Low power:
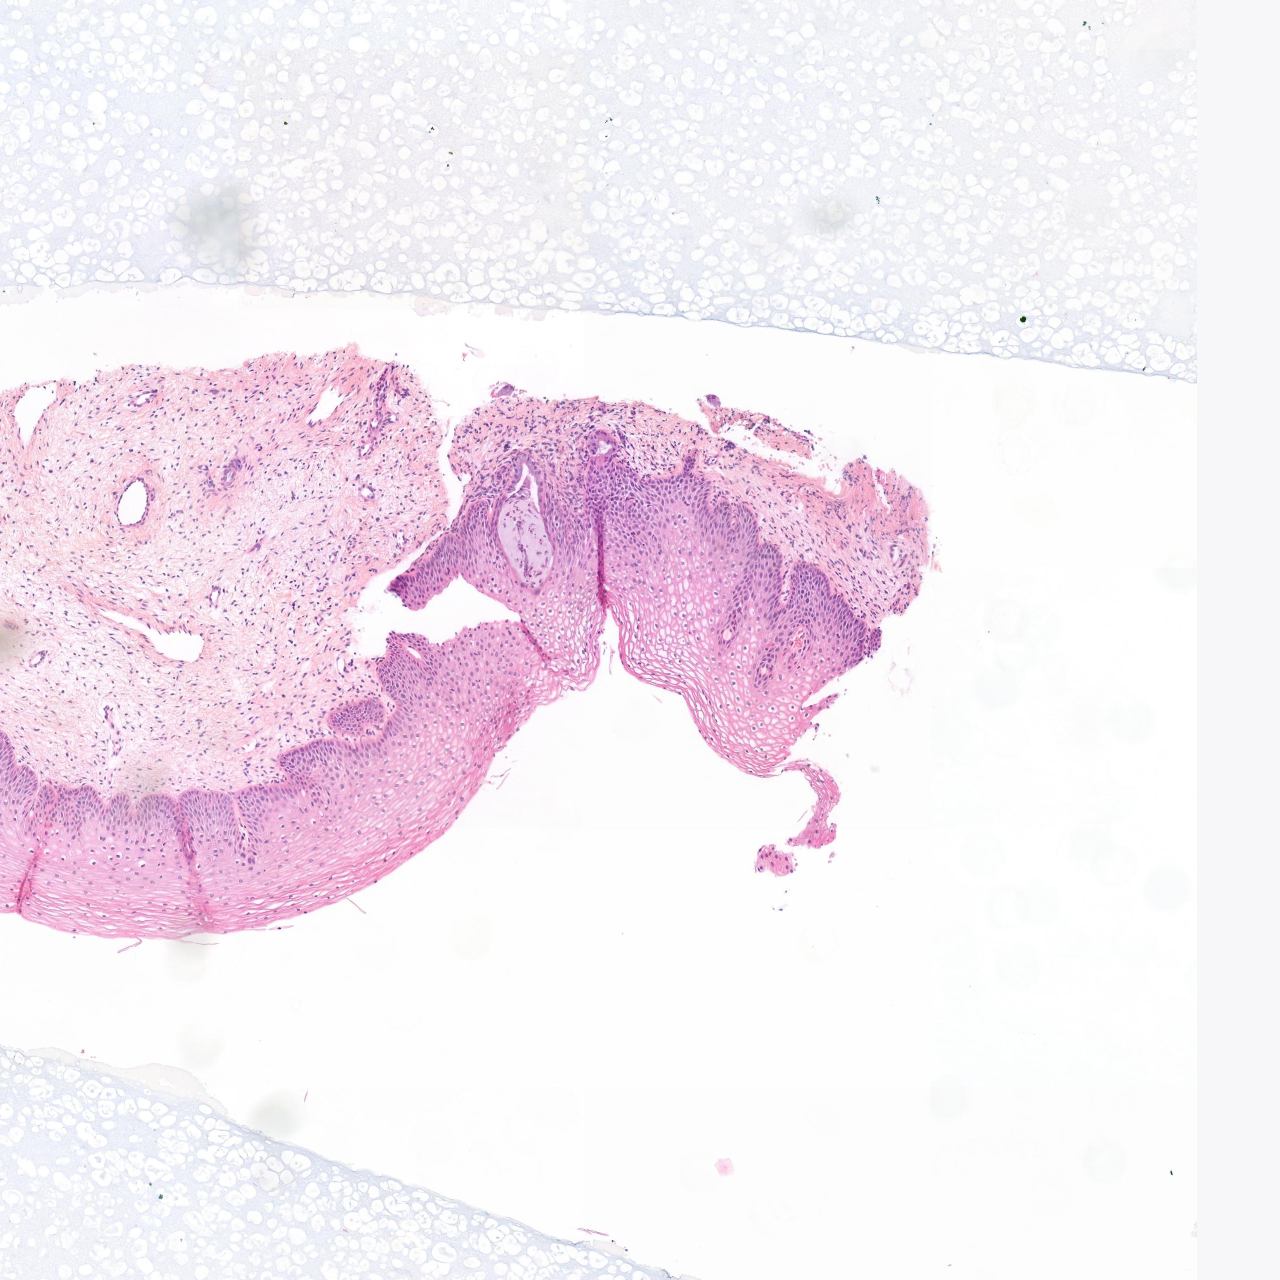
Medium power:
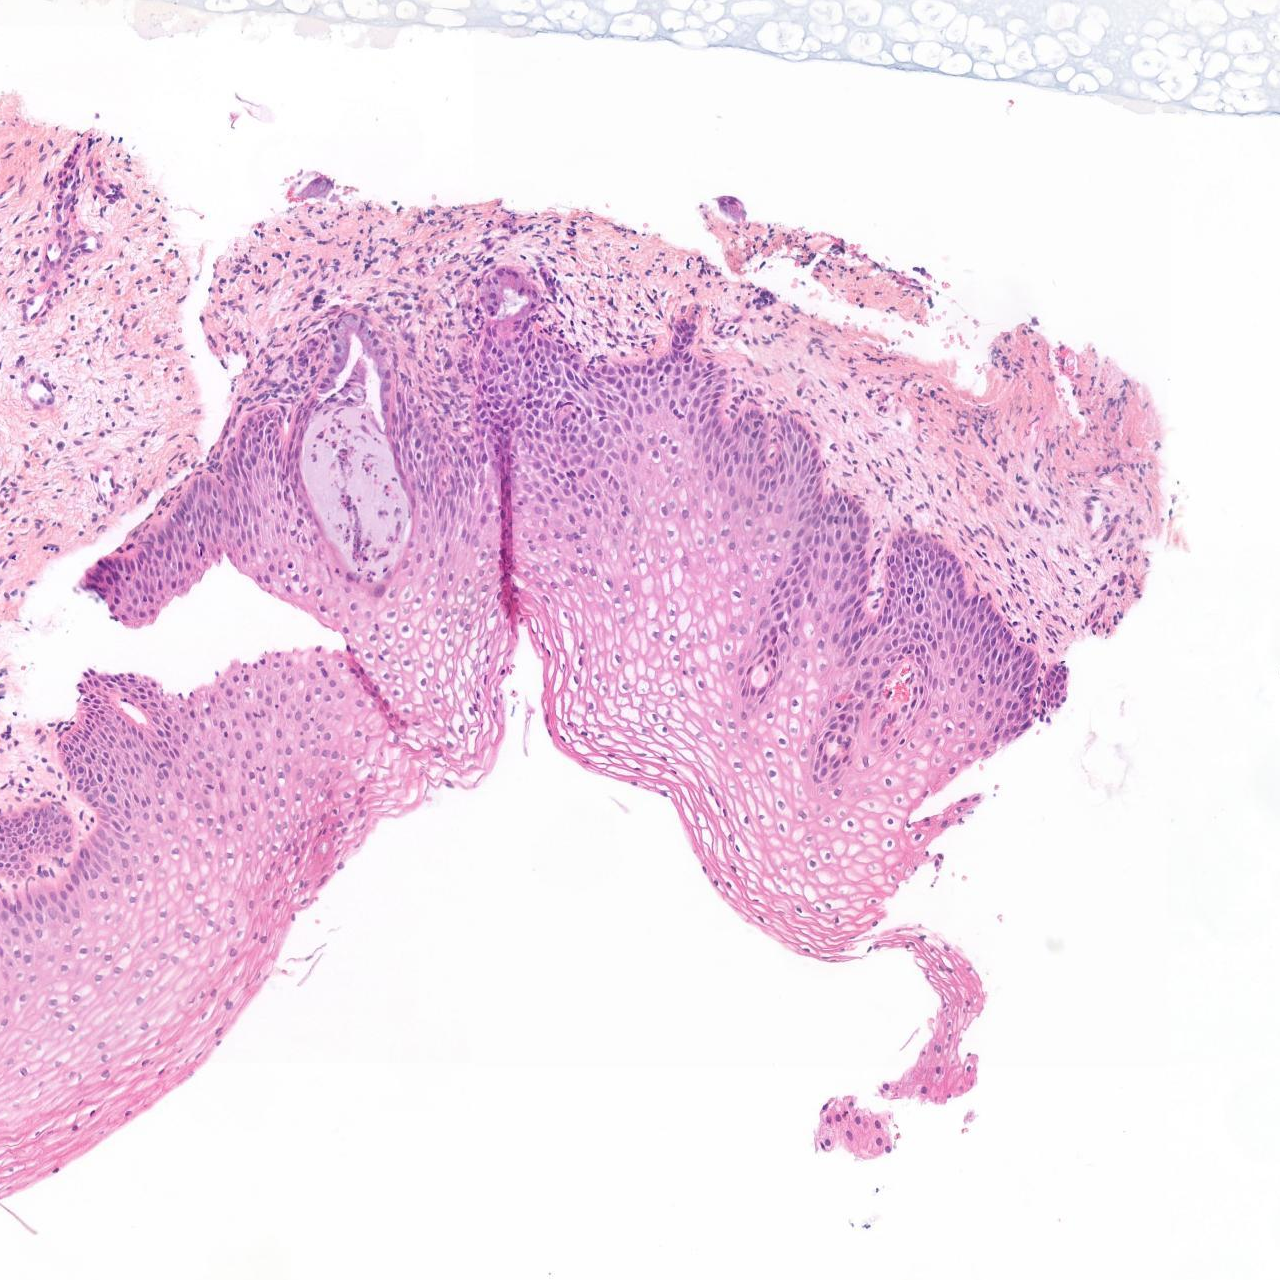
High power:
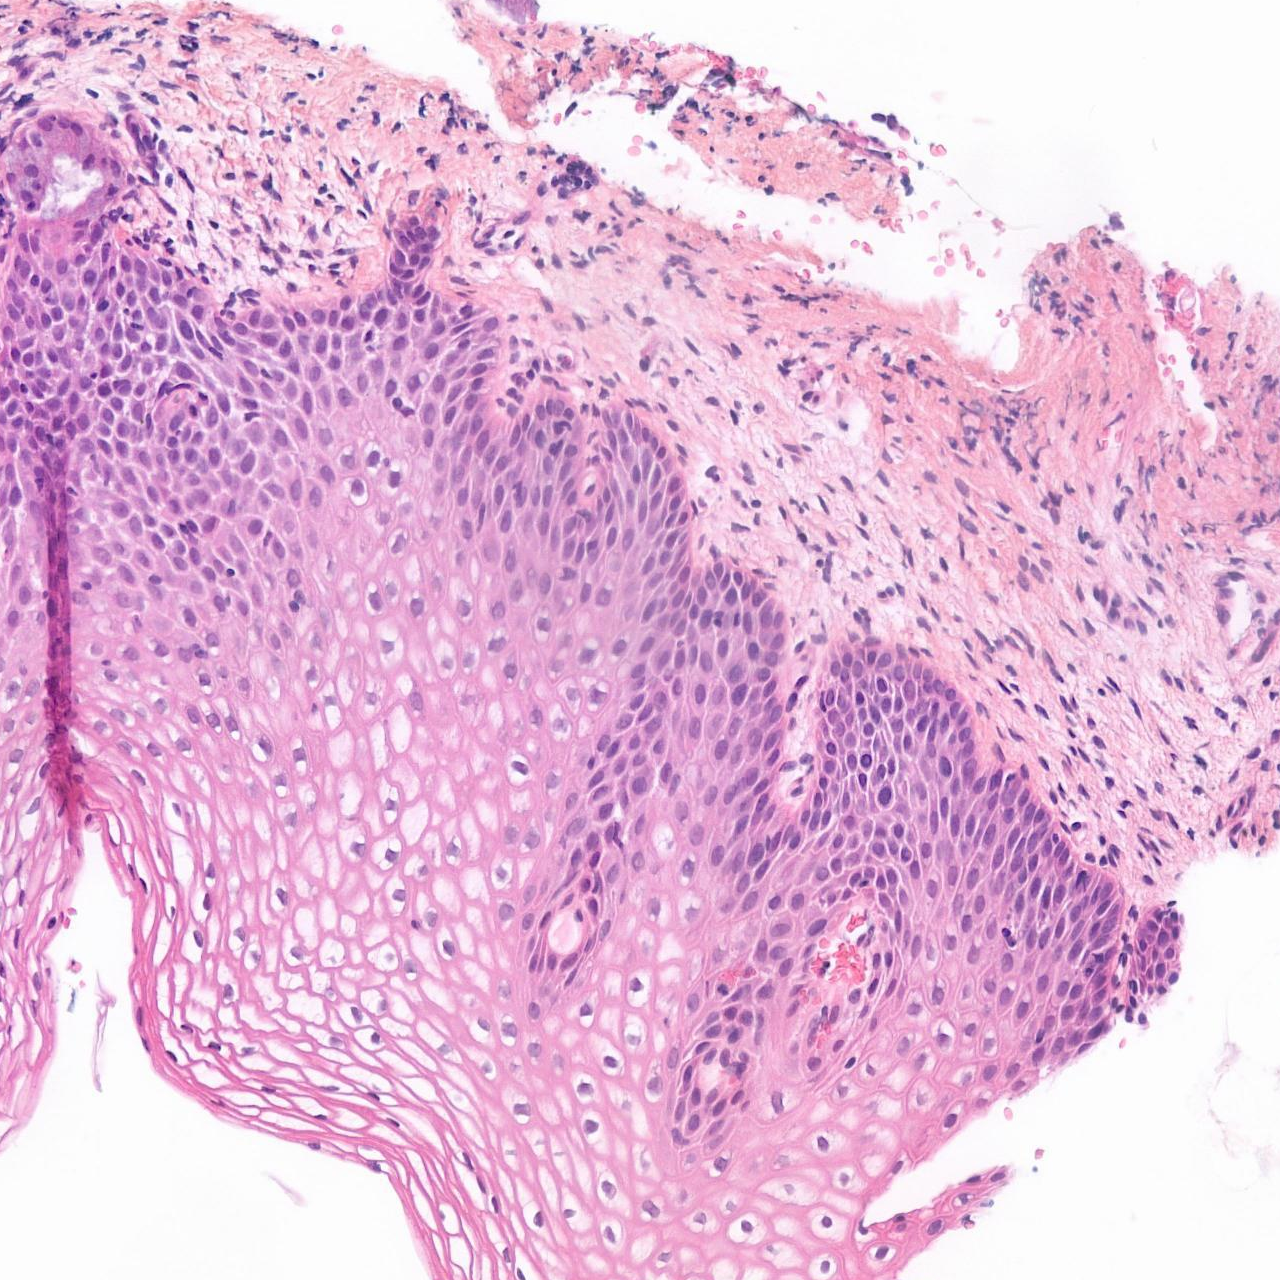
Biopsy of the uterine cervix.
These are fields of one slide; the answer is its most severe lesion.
Benign.